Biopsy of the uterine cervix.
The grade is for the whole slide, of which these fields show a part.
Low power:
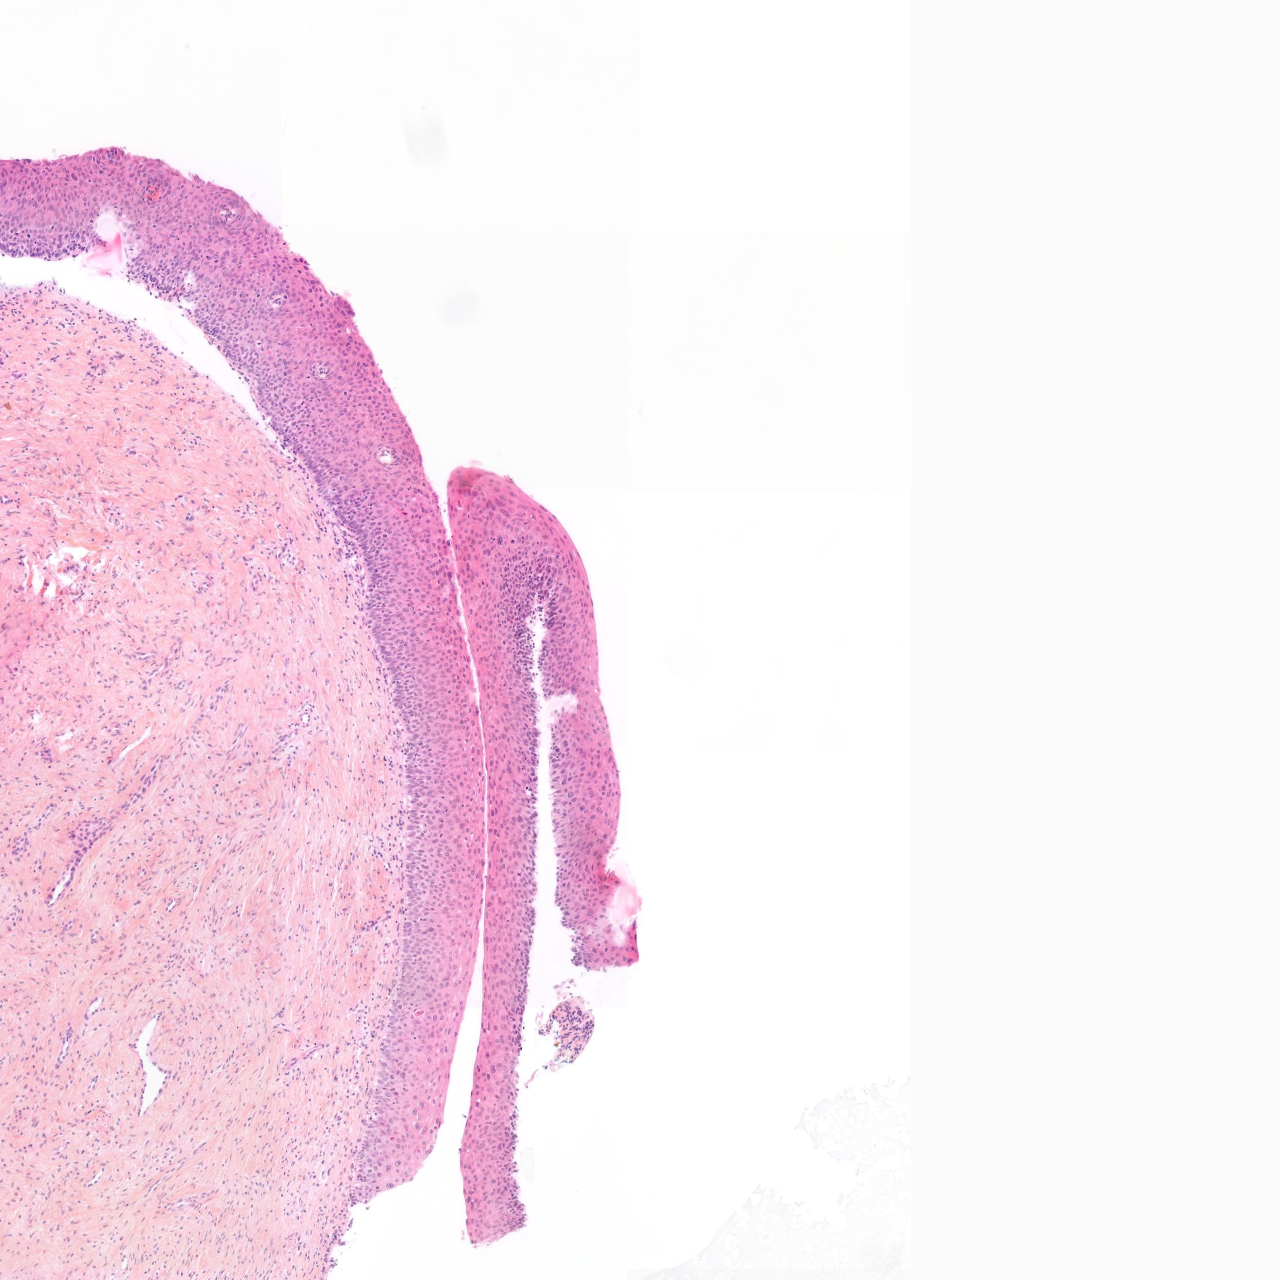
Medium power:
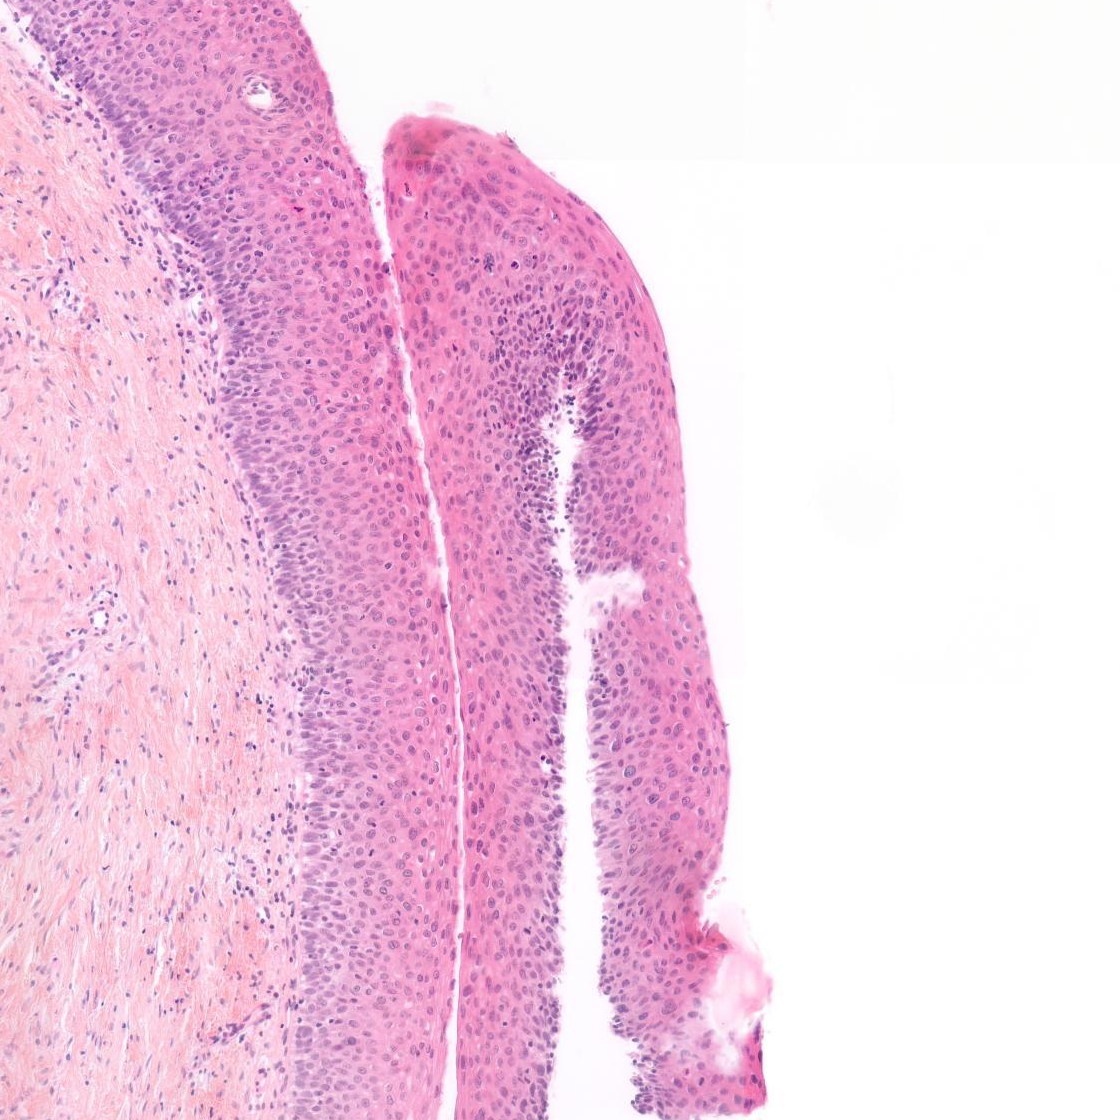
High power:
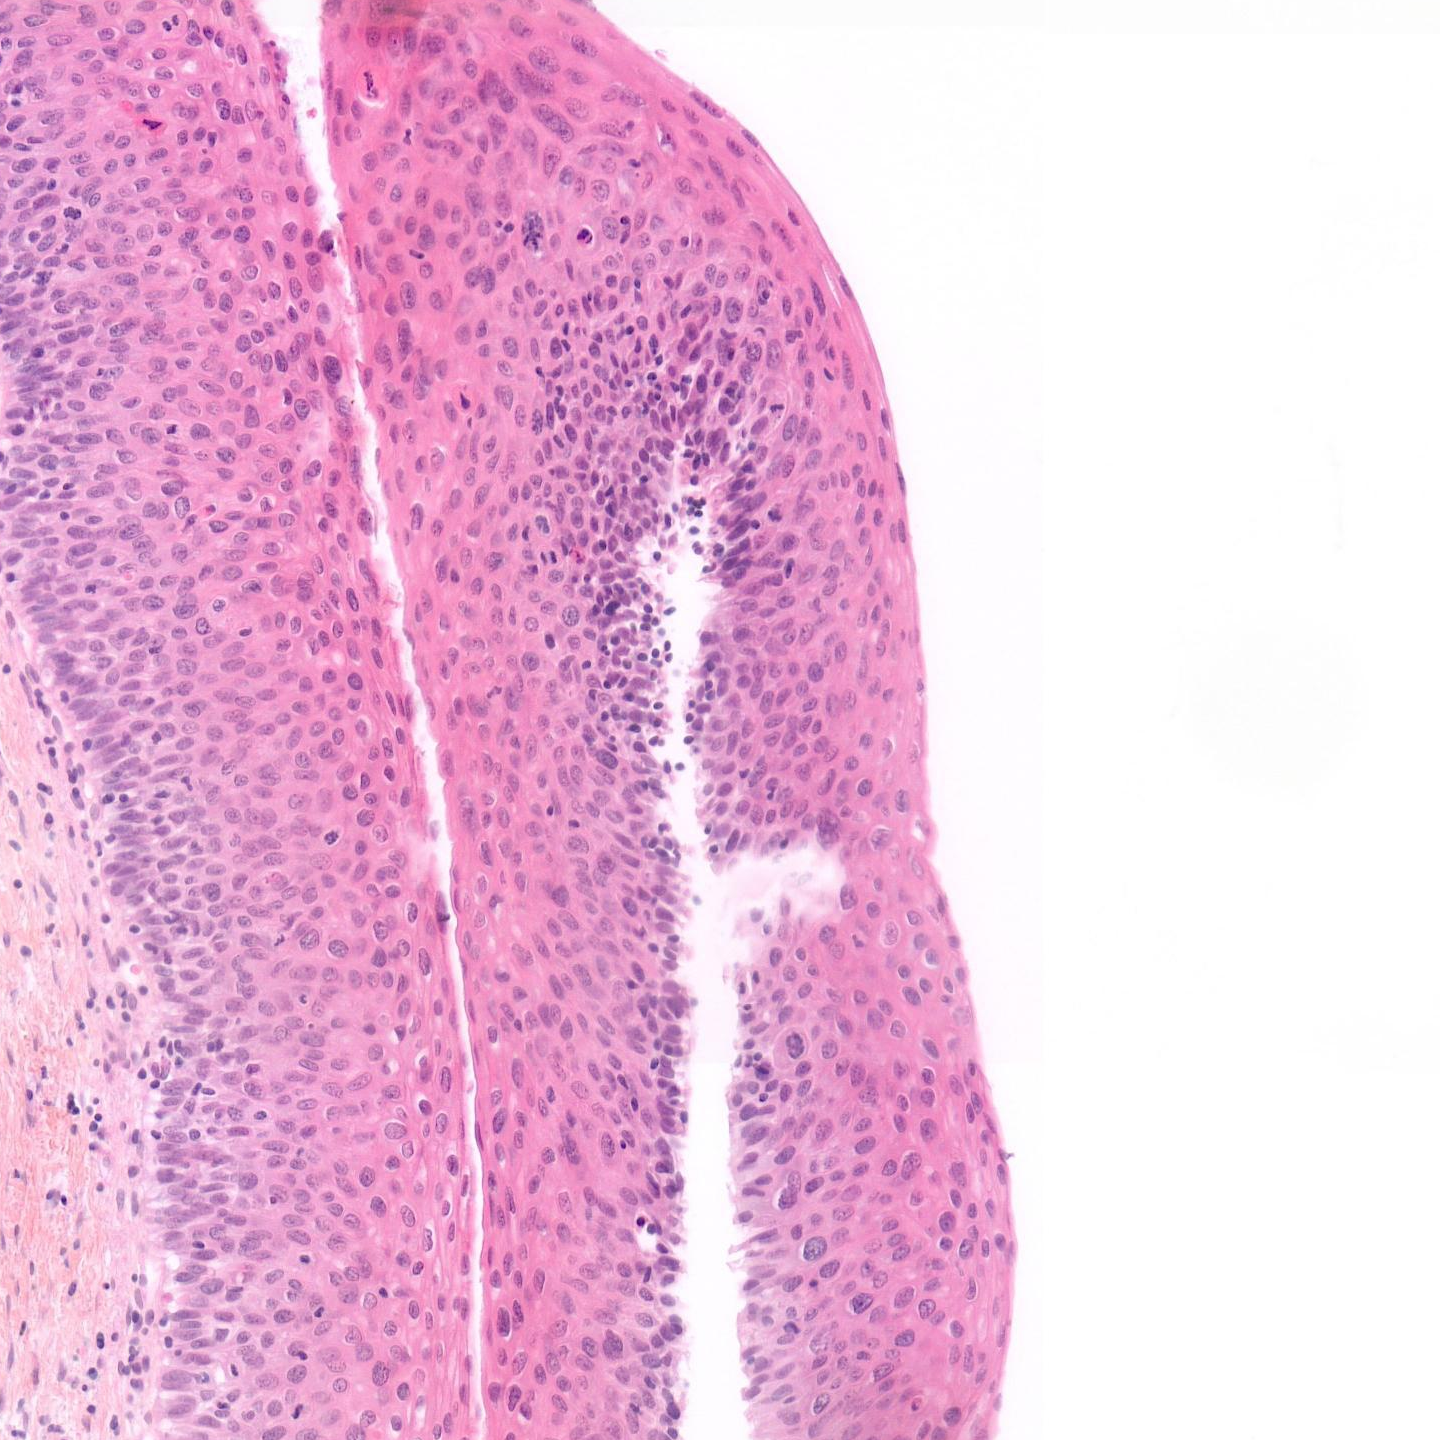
Most severe finding on the slide: high-grade squamous intraepithelial lesion.